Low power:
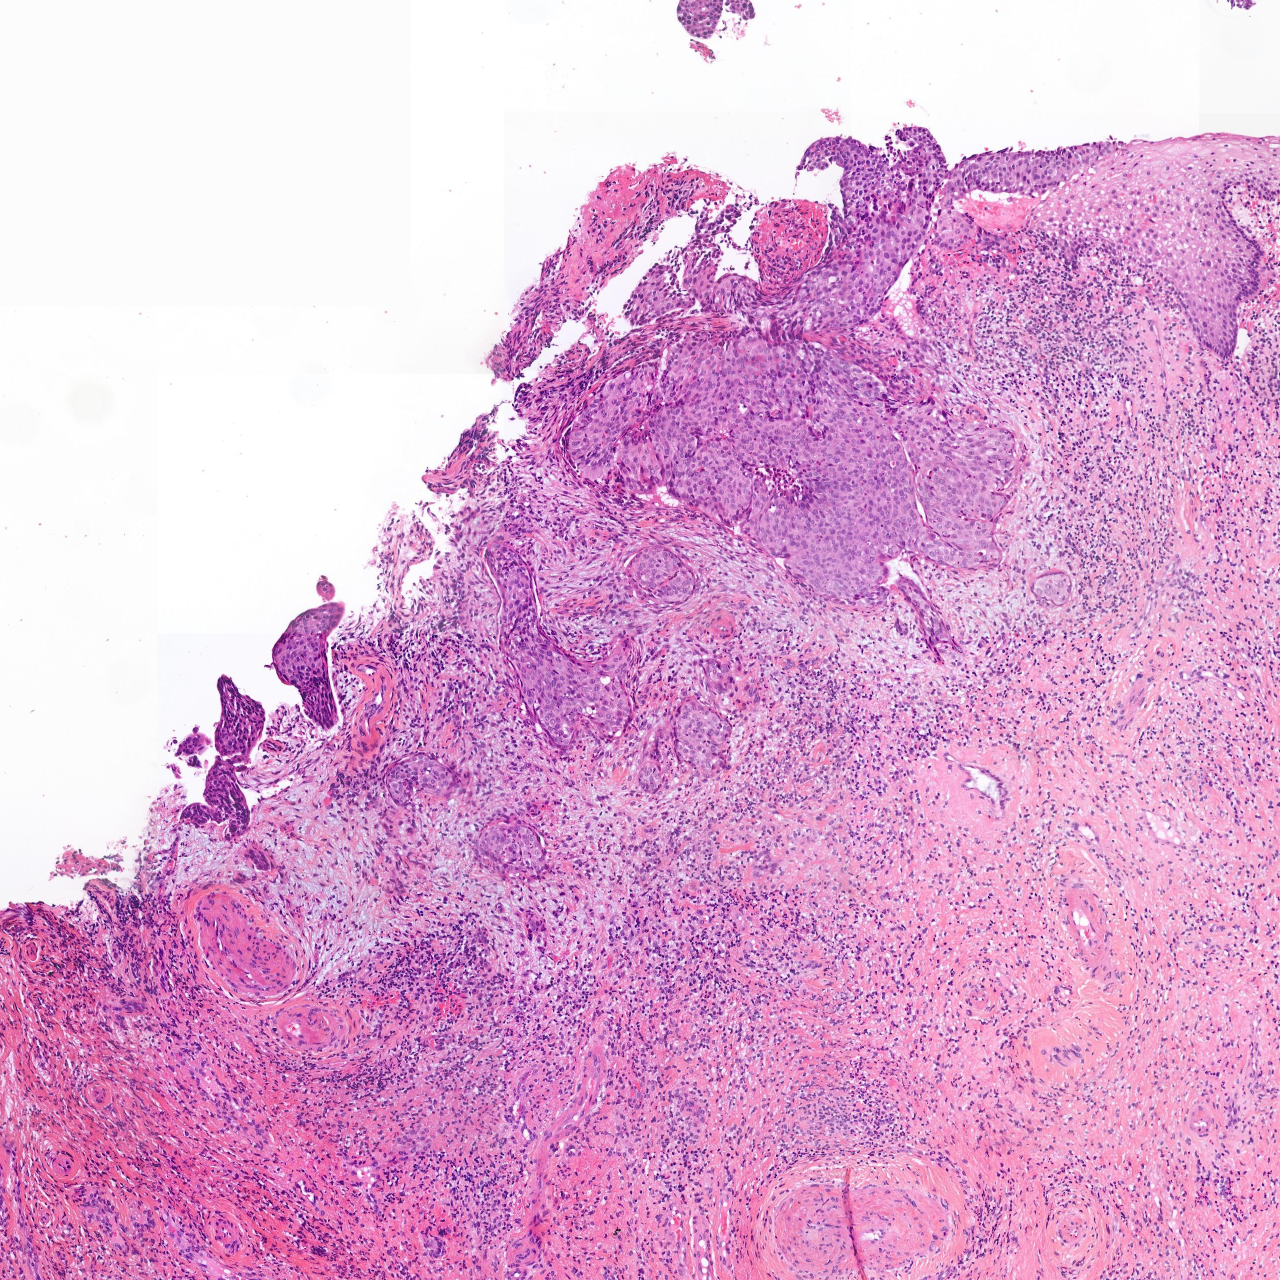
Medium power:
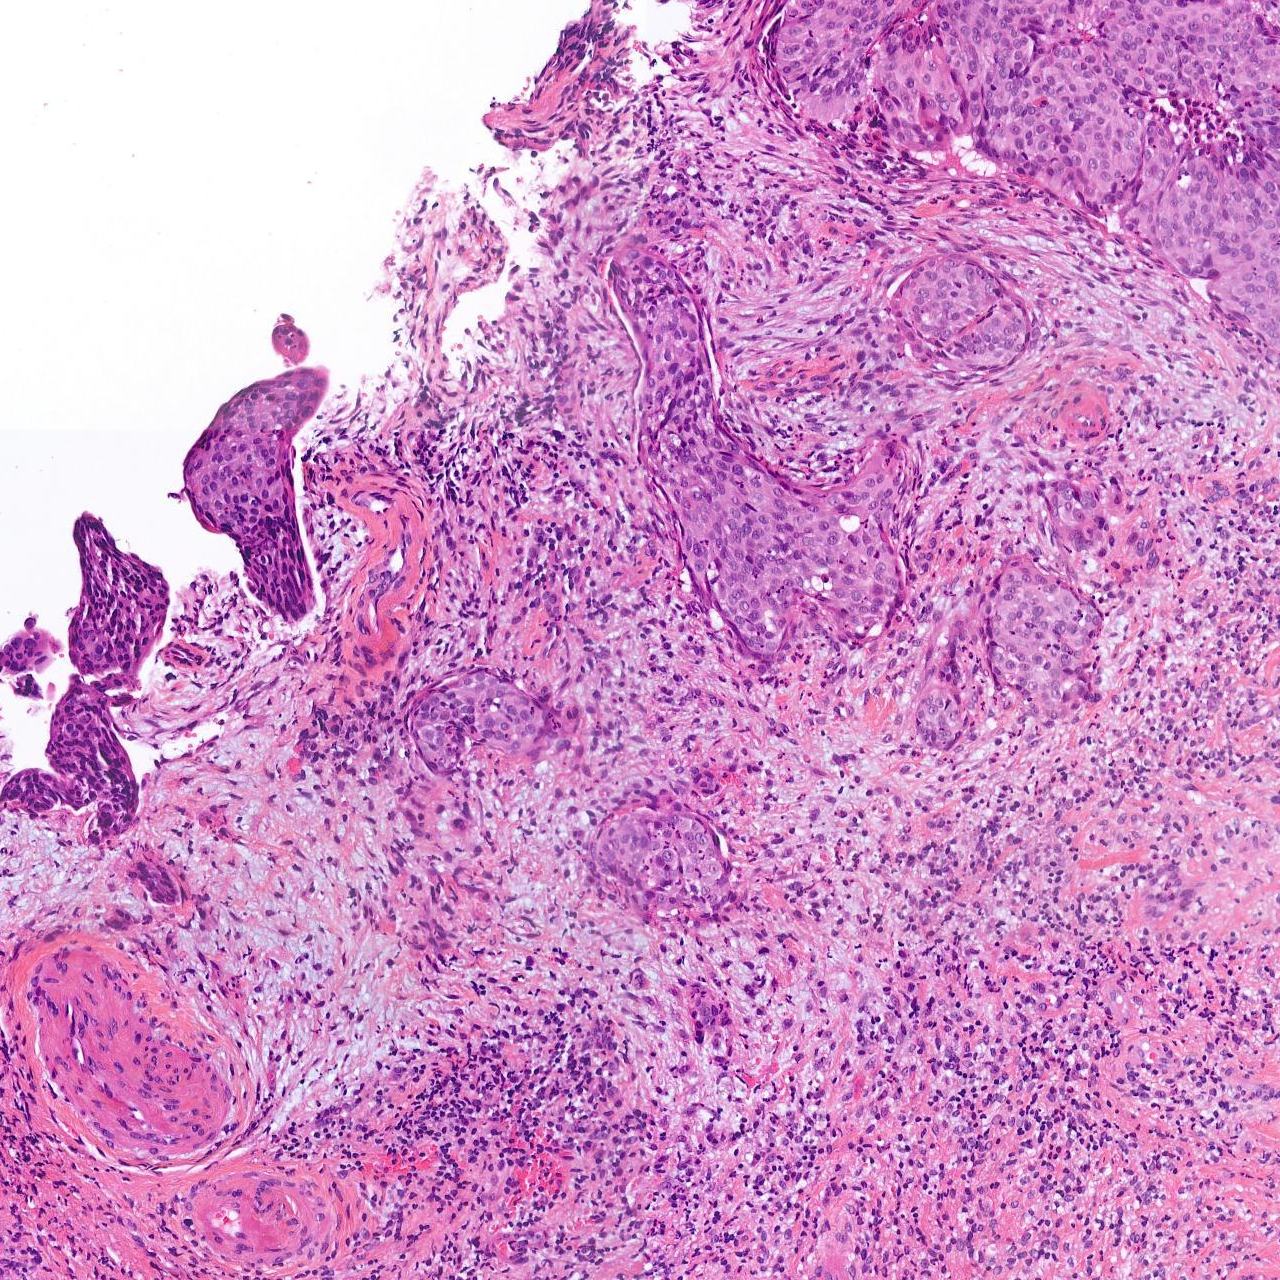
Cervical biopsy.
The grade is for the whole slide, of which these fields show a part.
Slide grade: invasive cancer (squamous carcinoma).